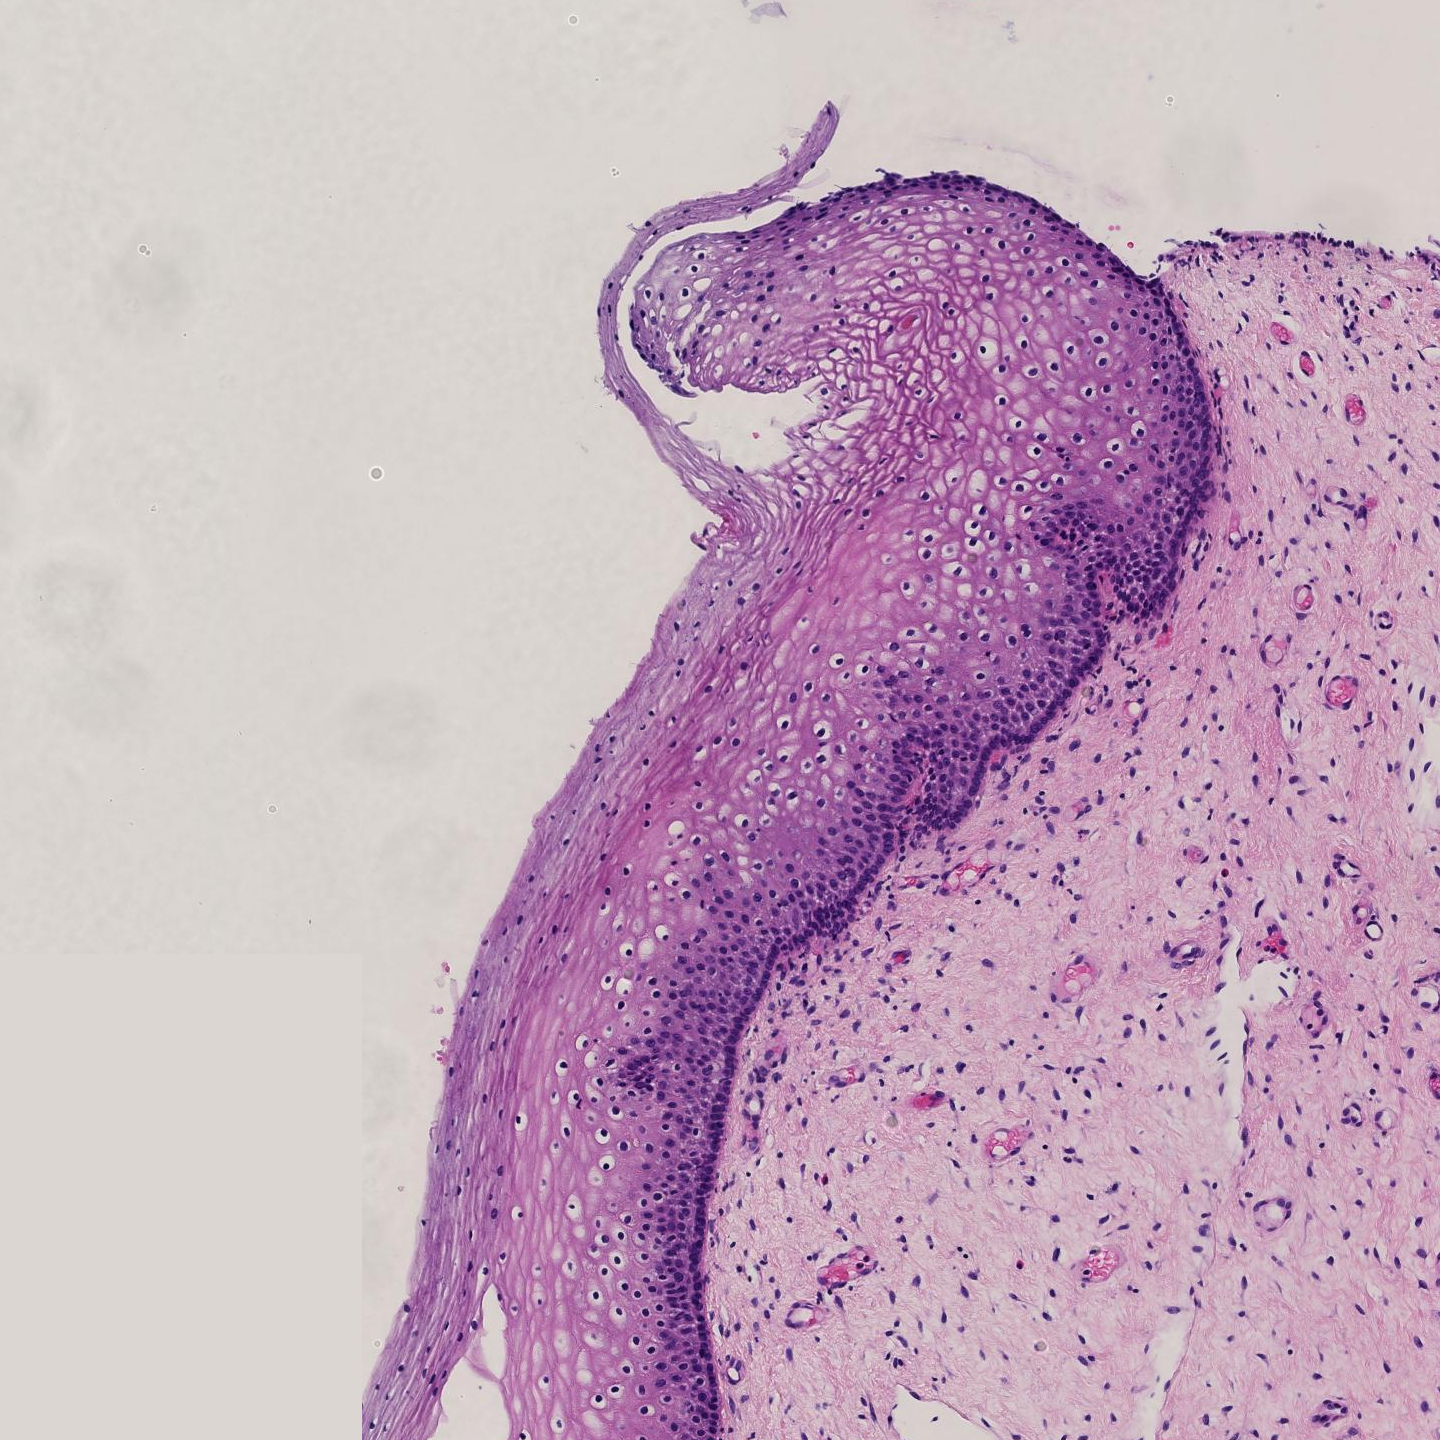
Cervical biopsy.
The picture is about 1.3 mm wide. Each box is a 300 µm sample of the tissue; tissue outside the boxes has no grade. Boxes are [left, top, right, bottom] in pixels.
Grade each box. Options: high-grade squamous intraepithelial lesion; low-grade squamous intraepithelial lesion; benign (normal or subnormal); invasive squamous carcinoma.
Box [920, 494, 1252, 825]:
Benign (normal or subnormal).
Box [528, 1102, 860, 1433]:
Benign (normal or subnormal).